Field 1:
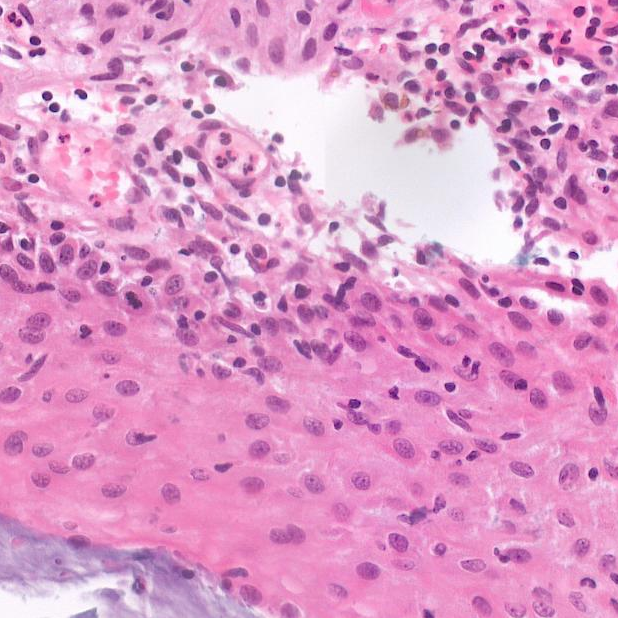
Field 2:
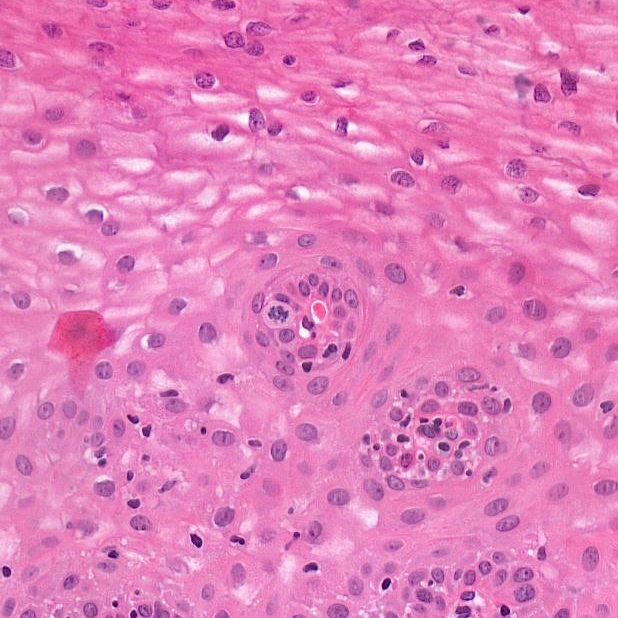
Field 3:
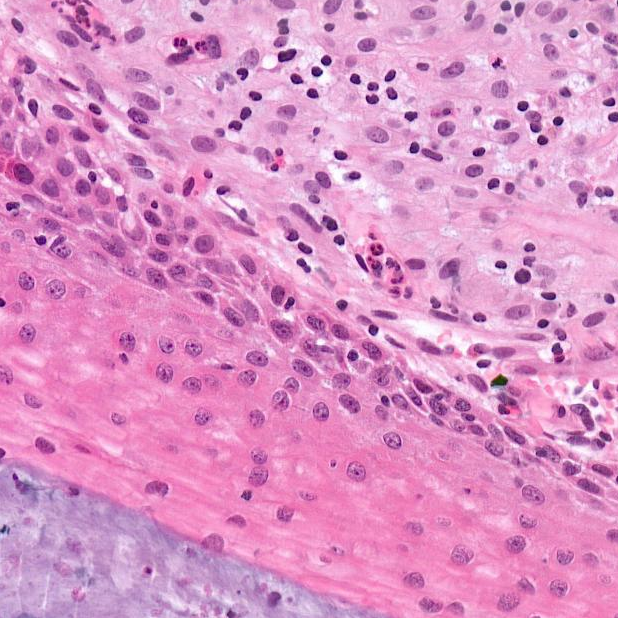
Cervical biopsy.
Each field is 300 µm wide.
Field 1: benign (normal or subnormal).
Field 2: benign (normal or subnormal).
Field 3: benign (normal or subnormal).